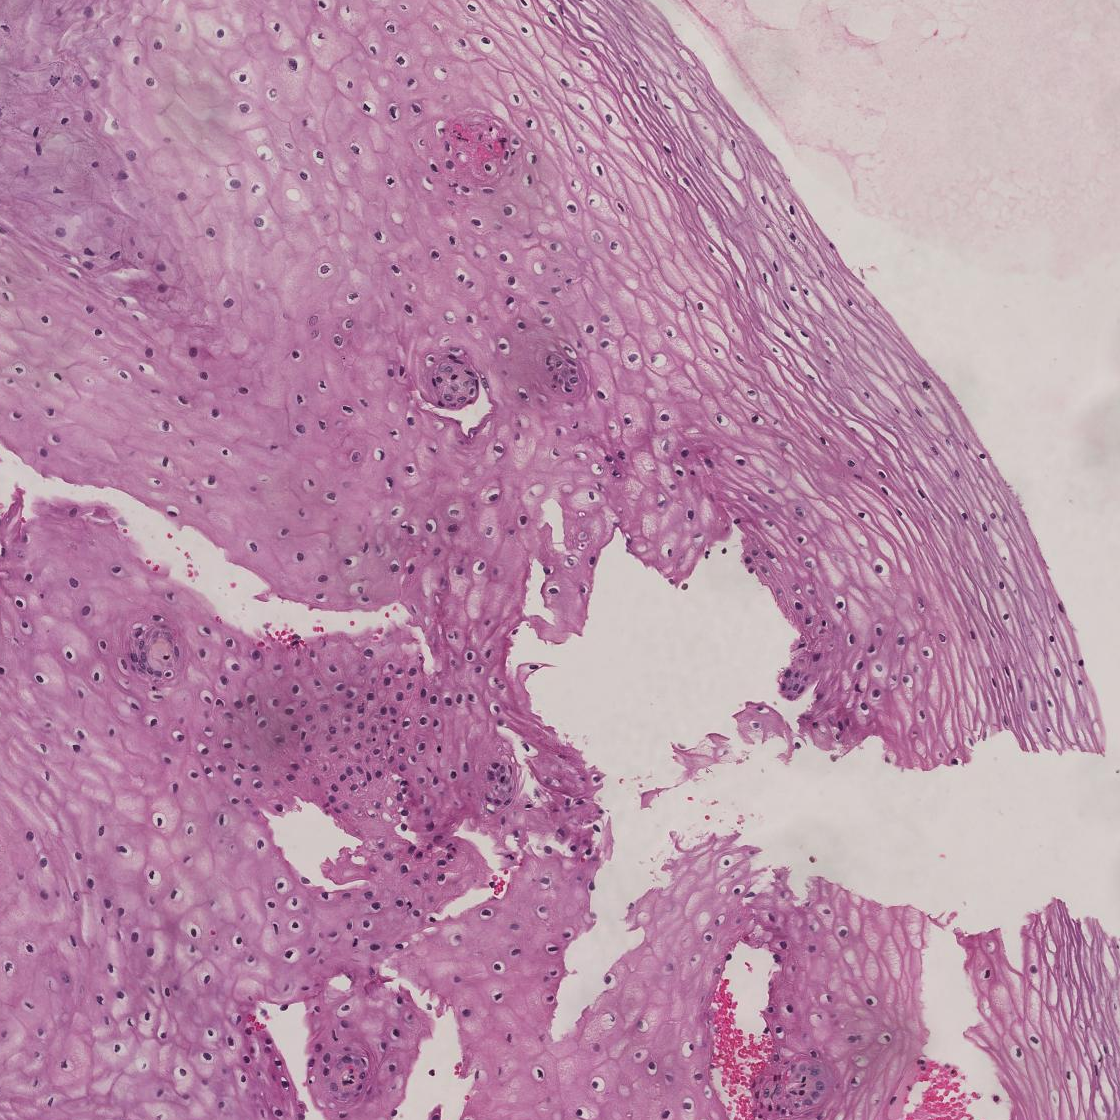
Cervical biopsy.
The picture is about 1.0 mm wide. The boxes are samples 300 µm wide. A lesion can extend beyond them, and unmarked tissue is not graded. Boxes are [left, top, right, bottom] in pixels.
Benign (normal or subnormal): [614, 424, 946, 755]